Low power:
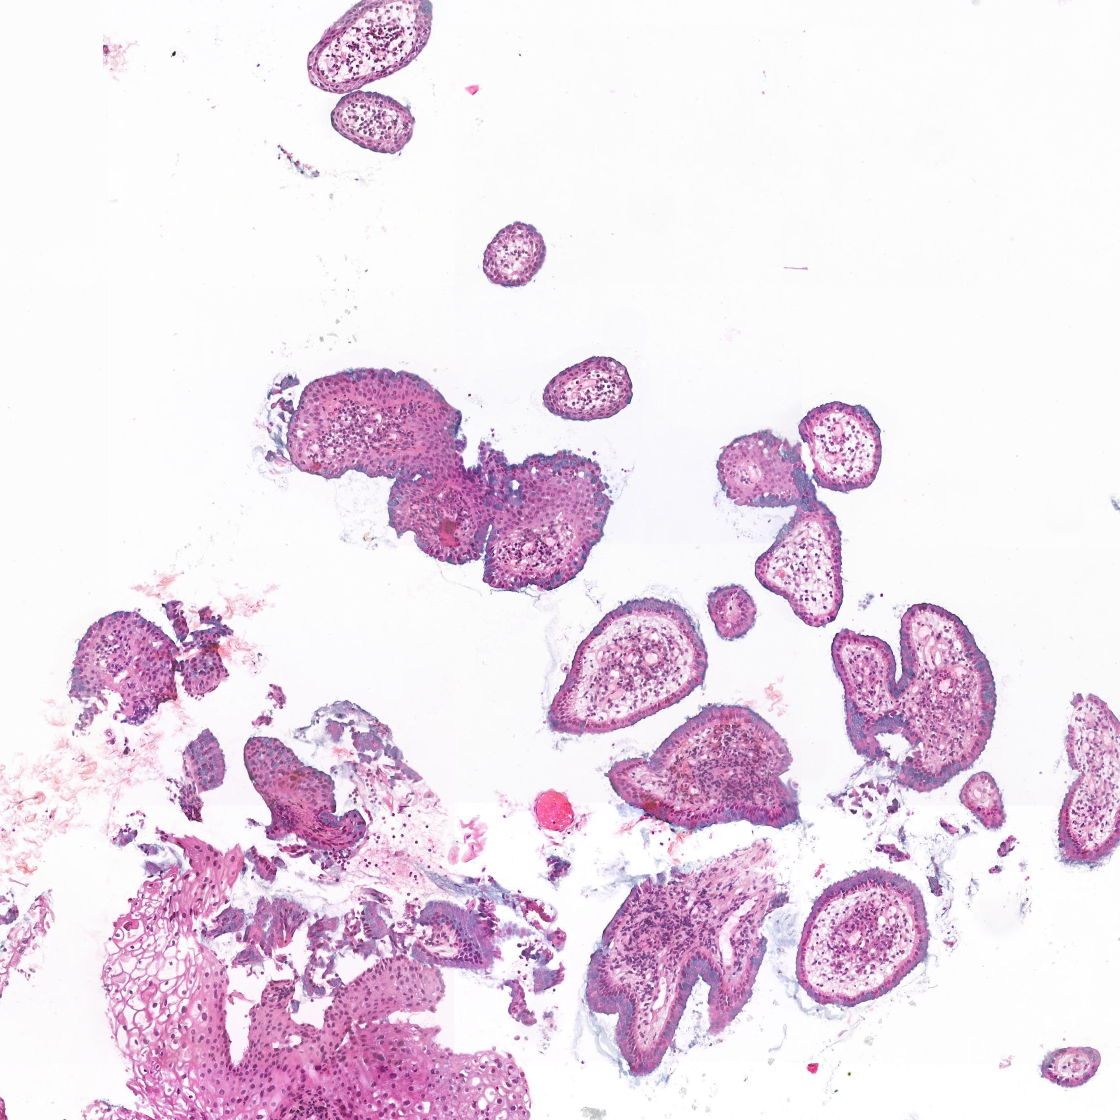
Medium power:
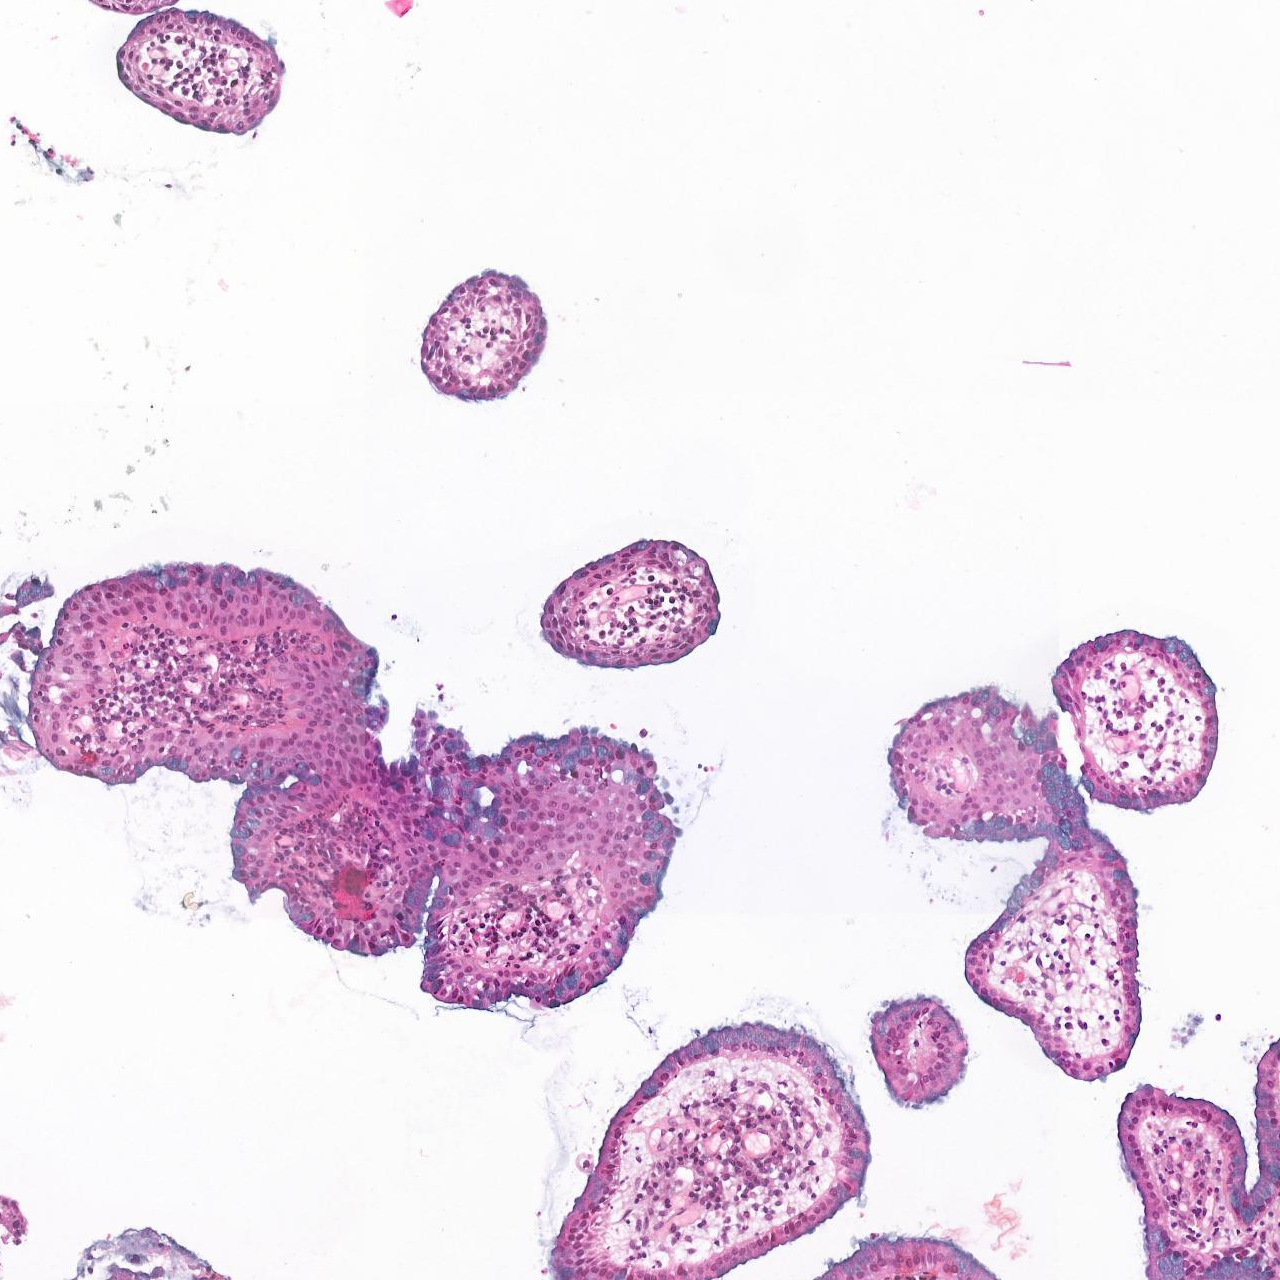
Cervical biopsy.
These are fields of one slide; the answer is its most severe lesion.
Benign.